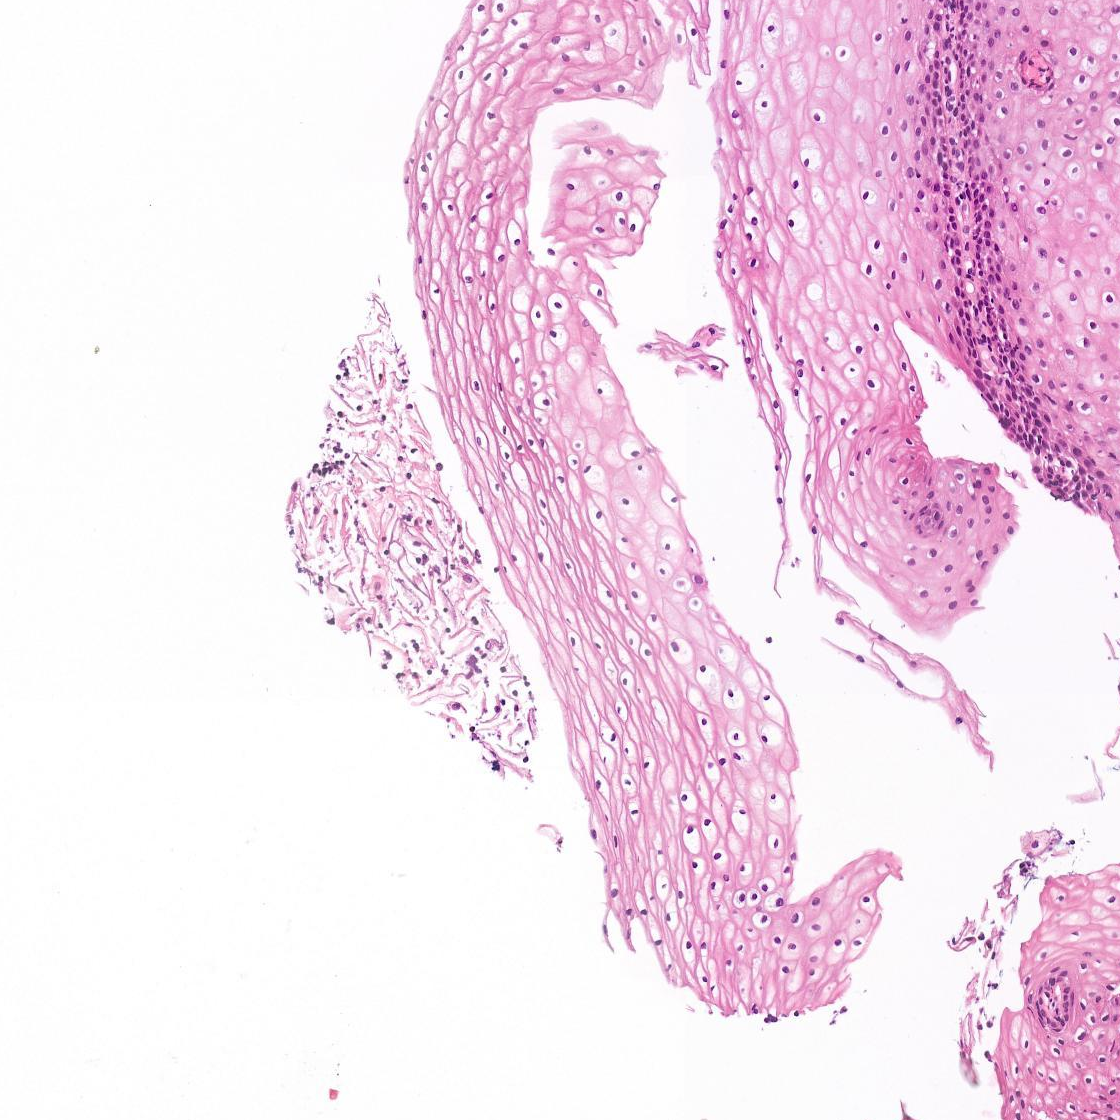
Biopsy of the uterine cervix.
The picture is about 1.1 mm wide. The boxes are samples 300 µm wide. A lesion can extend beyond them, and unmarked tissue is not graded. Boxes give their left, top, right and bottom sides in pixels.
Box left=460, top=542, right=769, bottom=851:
Benign.